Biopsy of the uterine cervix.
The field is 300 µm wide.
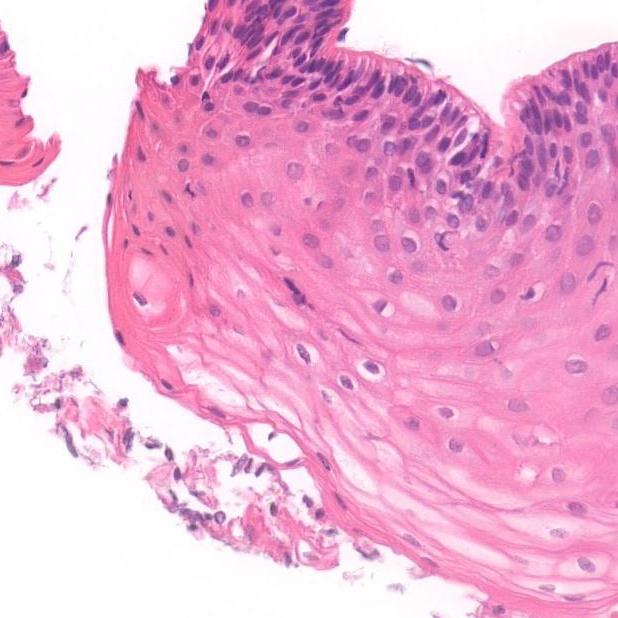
Benign.